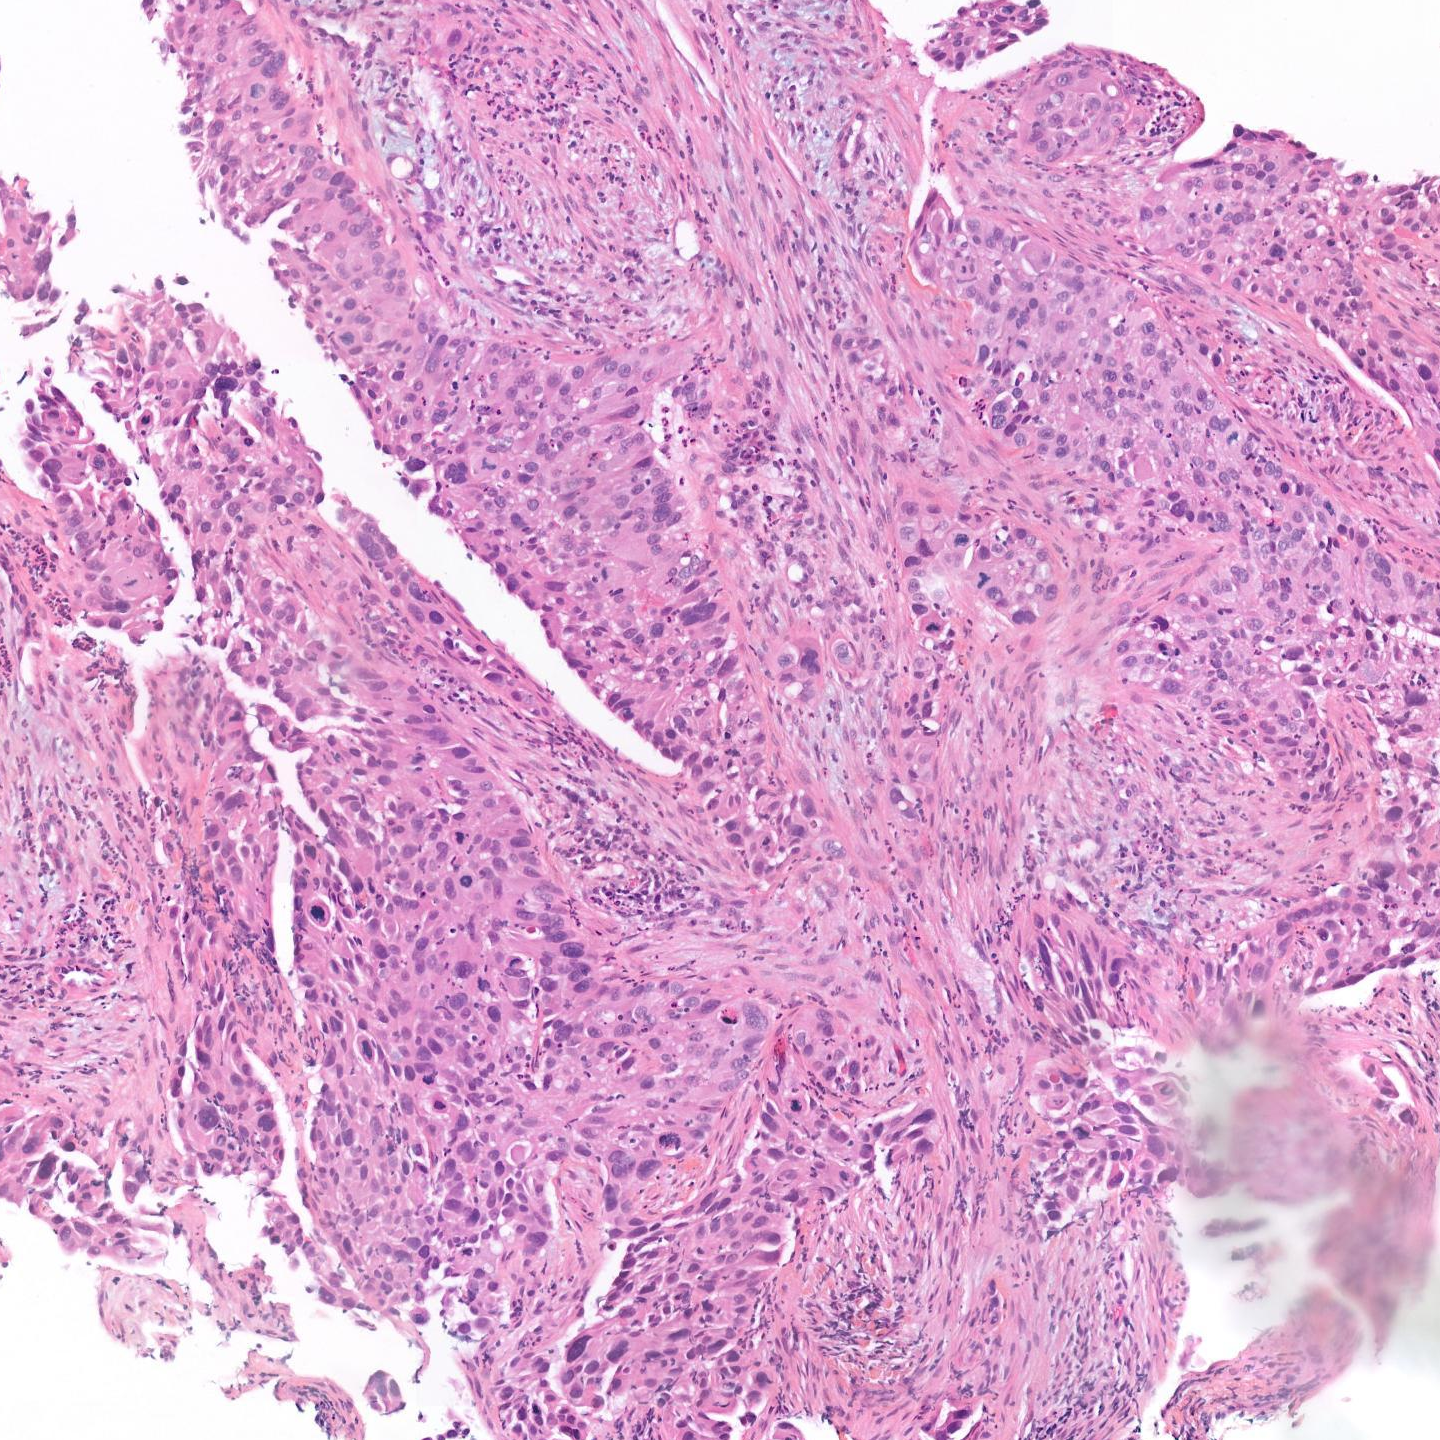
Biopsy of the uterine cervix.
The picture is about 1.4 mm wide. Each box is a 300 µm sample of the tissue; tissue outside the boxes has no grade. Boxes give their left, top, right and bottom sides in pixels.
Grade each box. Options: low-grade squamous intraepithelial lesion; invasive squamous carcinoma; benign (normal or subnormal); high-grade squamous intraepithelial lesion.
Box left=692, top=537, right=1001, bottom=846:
Invasive squamous carcinoma.